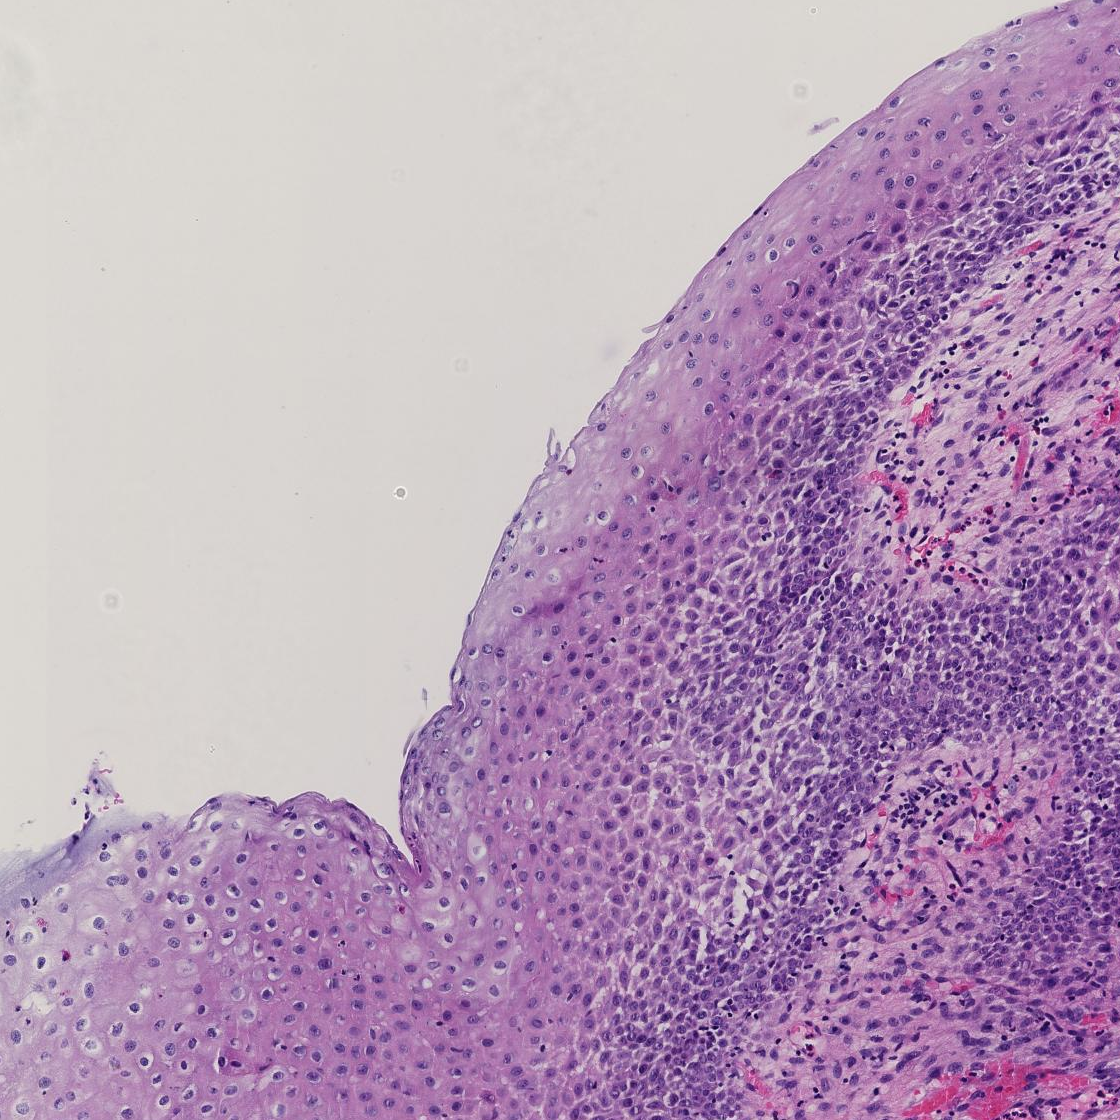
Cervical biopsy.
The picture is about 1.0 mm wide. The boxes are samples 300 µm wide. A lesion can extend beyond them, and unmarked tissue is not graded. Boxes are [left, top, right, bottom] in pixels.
Benign (normal or subnormal): [588, 706, 920, 1037]